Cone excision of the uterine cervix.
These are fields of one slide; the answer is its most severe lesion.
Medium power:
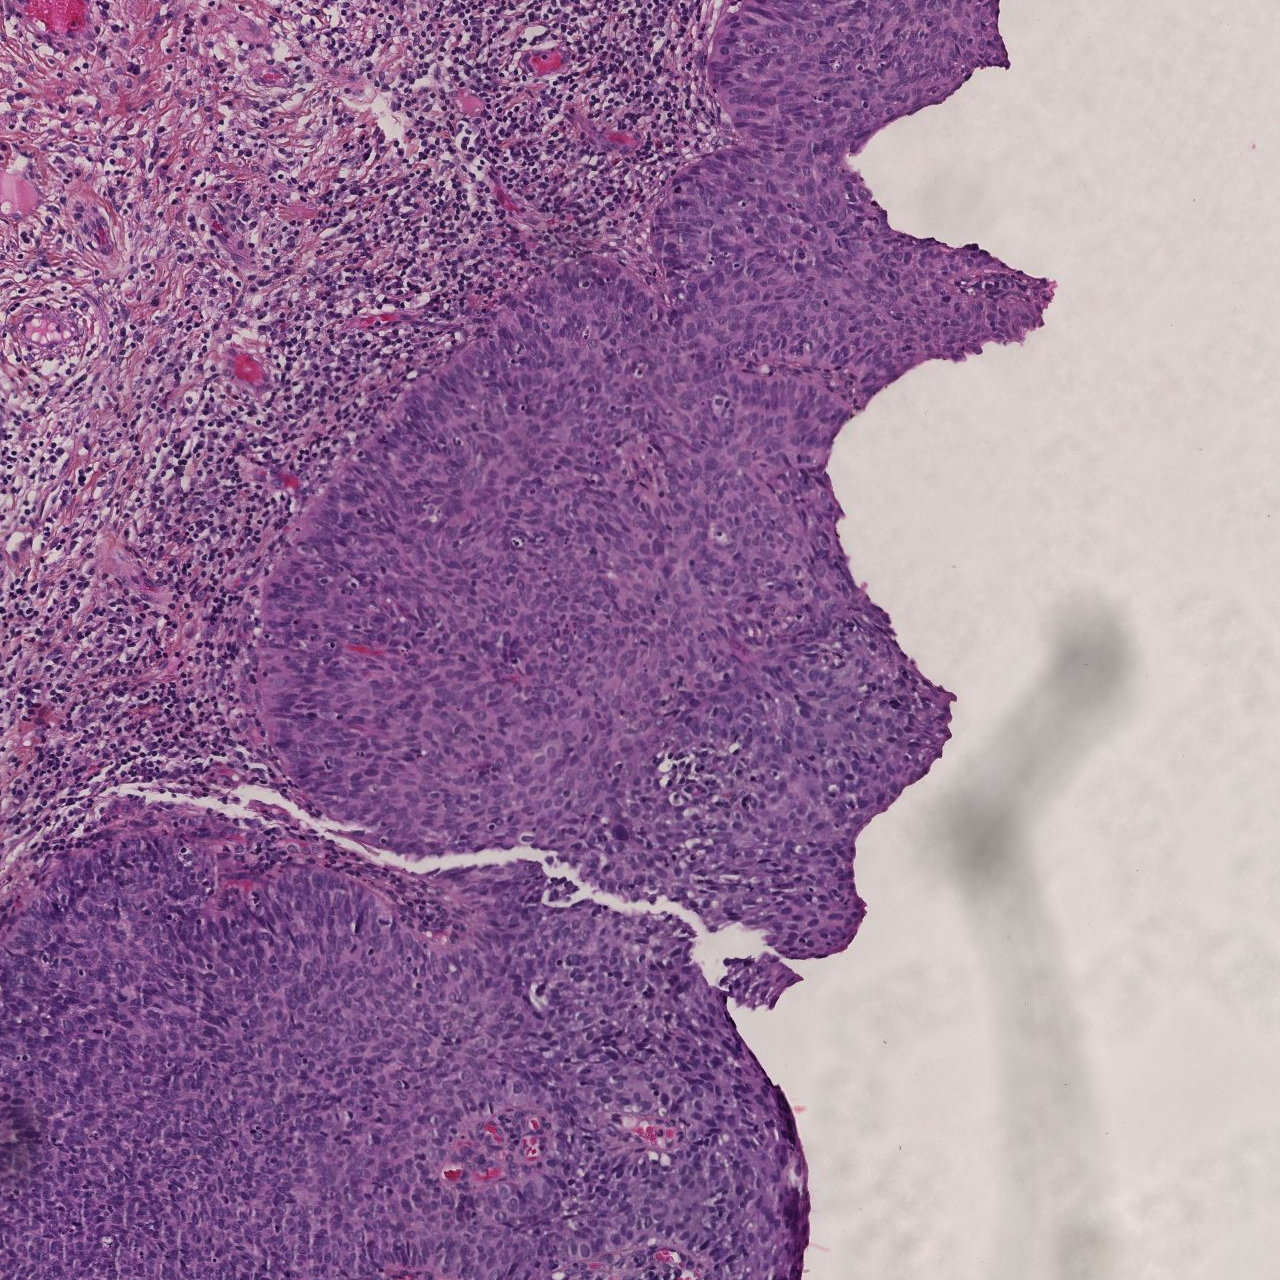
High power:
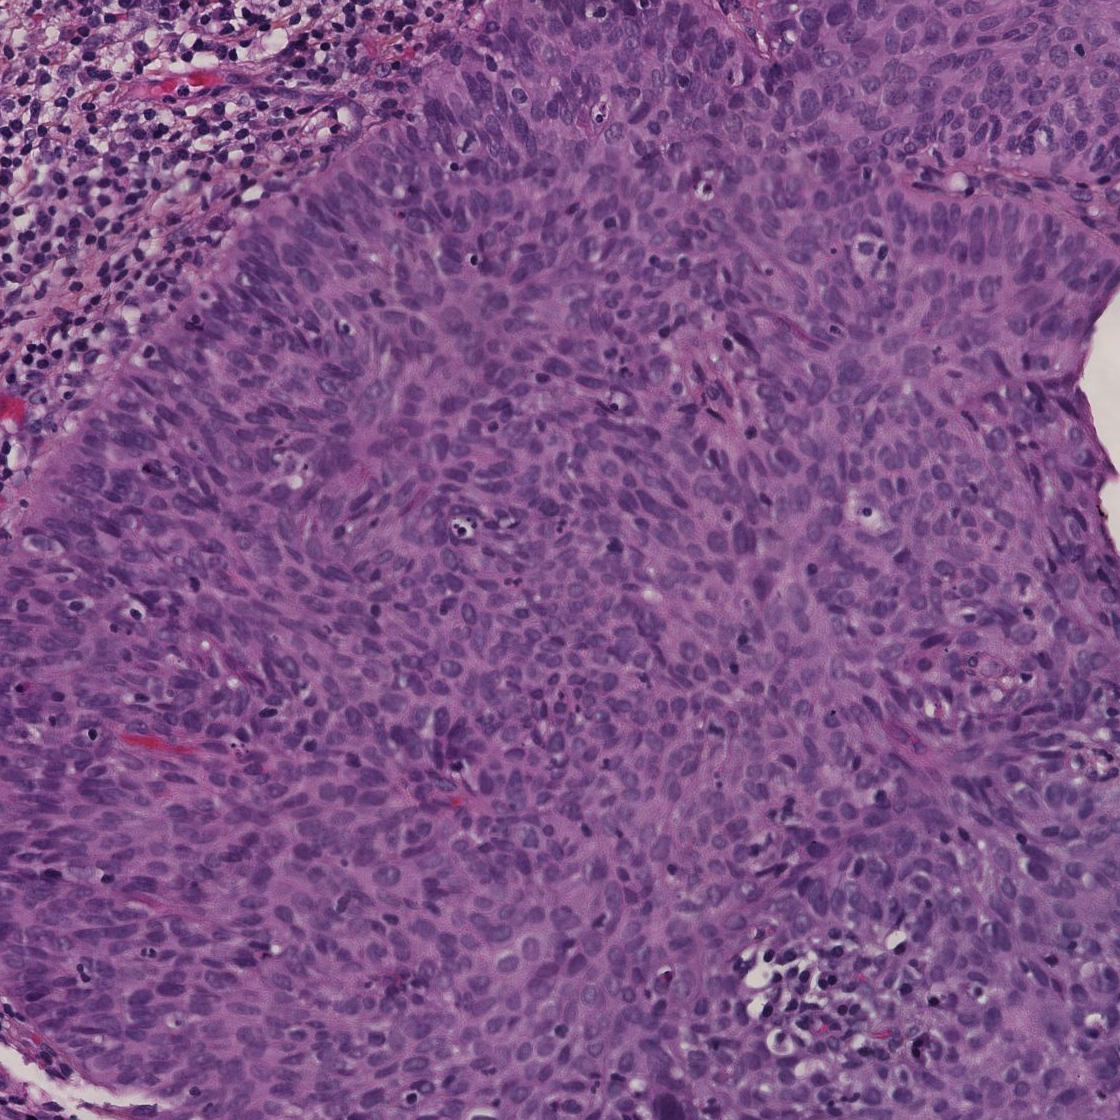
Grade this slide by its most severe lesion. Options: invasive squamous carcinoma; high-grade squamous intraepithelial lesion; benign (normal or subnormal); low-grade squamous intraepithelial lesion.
High-grade squamous intraepithelial lesion.